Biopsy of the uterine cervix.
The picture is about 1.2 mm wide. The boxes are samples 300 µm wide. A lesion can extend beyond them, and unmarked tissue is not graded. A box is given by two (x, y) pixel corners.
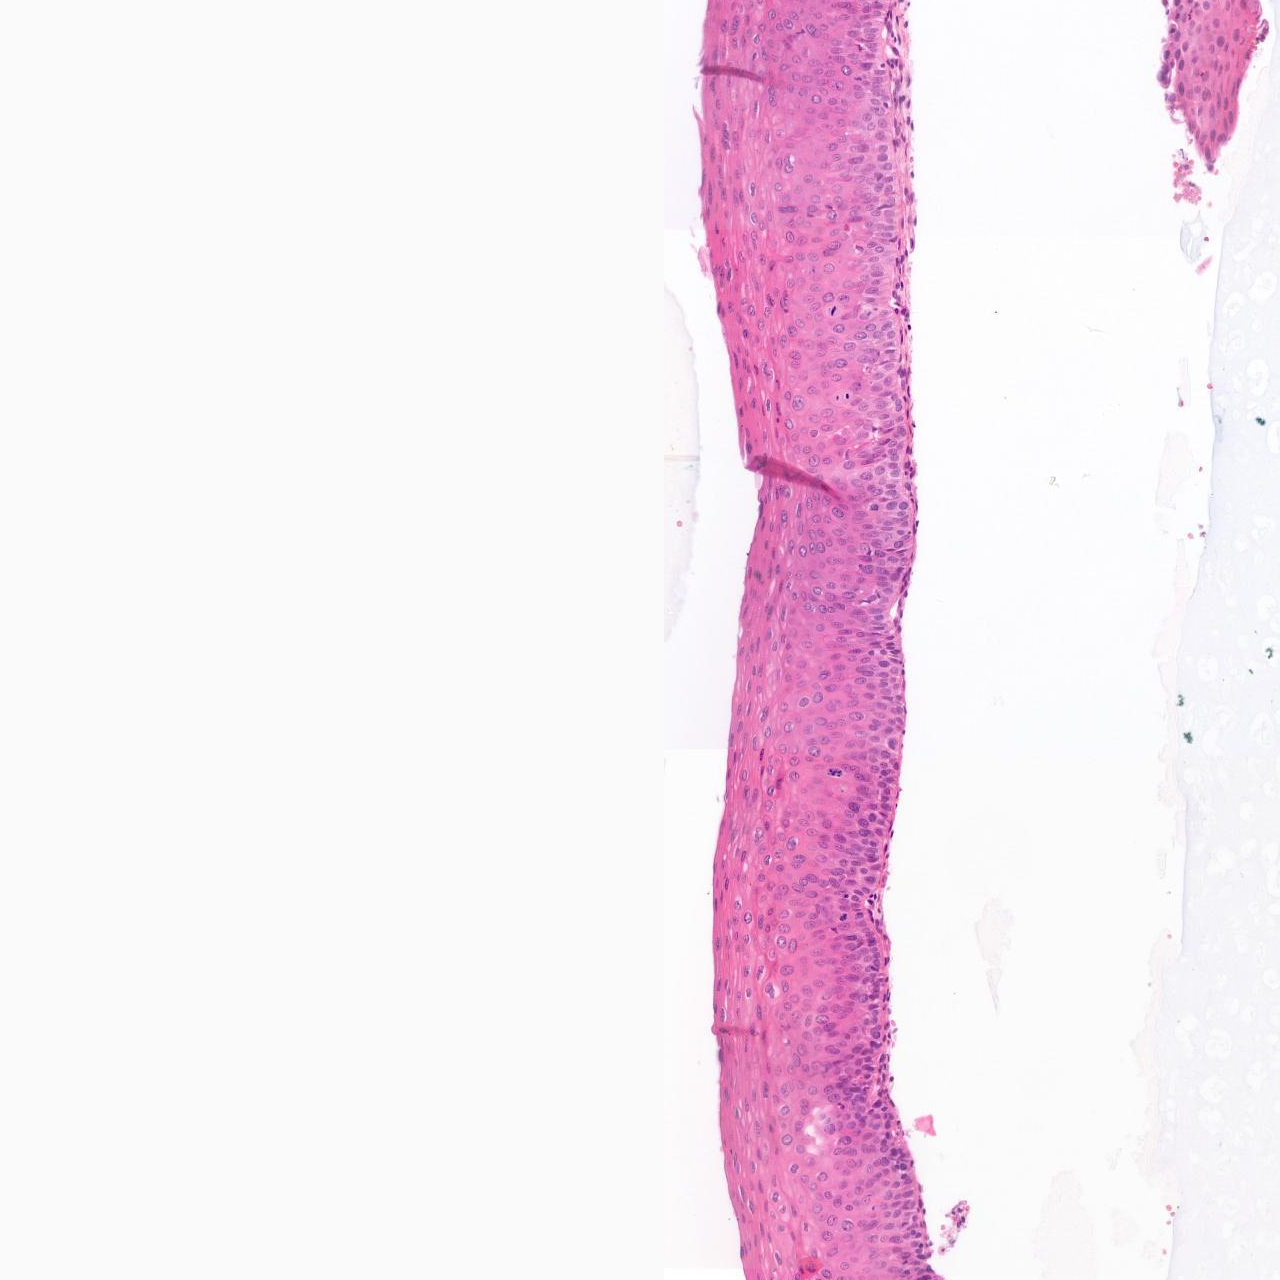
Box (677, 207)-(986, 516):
Low-grade squamous intraepithelial lesion.
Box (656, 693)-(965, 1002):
Low-grade squamous intraepithelial lesion.